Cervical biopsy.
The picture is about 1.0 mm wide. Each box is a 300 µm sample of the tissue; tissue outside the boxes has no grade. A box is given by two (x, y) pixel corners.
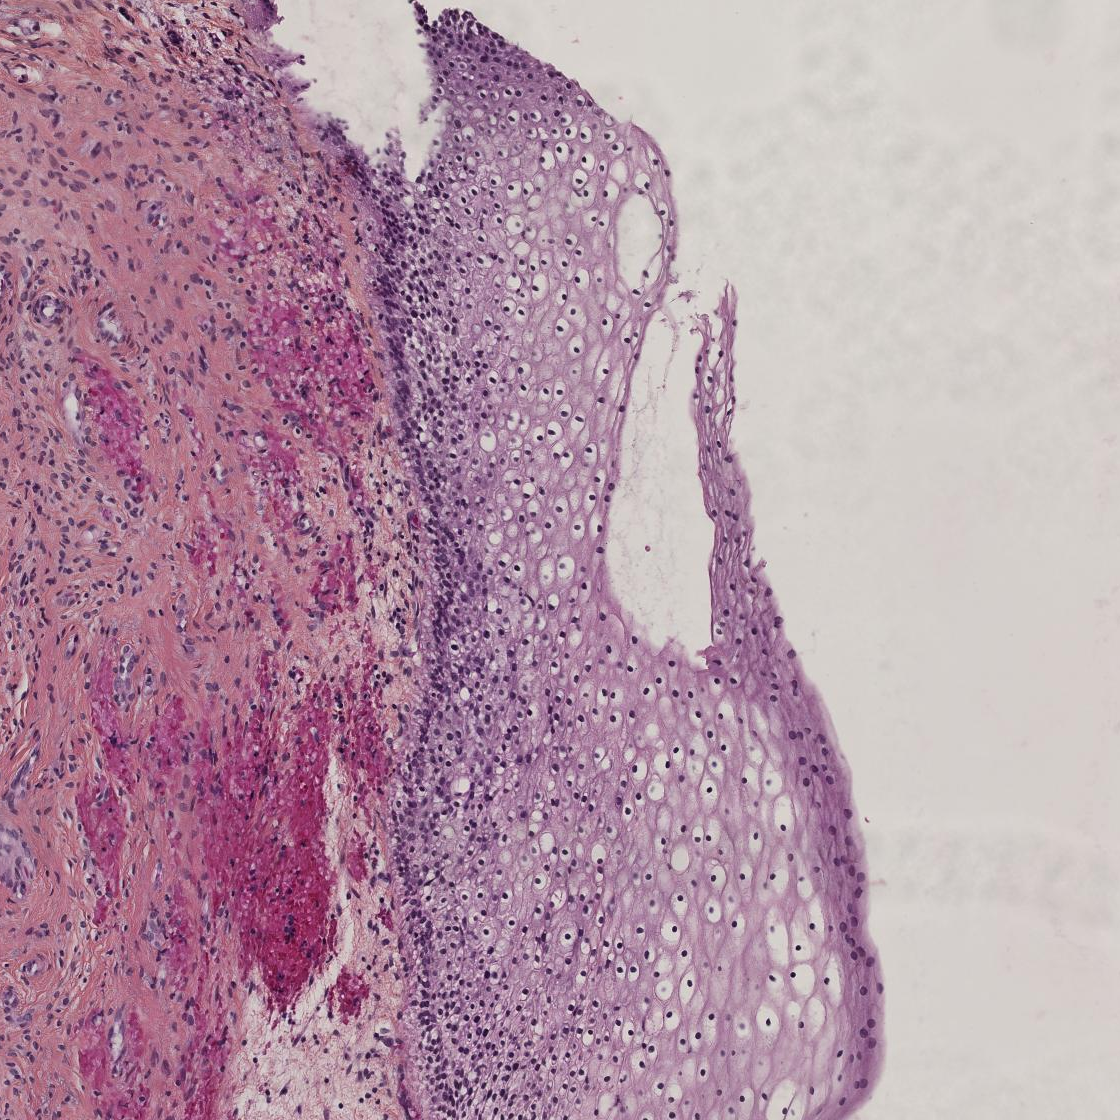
Benign (normal or subnormal): (265, 259)-(597, 590); (277, 755)-(609, 1086)